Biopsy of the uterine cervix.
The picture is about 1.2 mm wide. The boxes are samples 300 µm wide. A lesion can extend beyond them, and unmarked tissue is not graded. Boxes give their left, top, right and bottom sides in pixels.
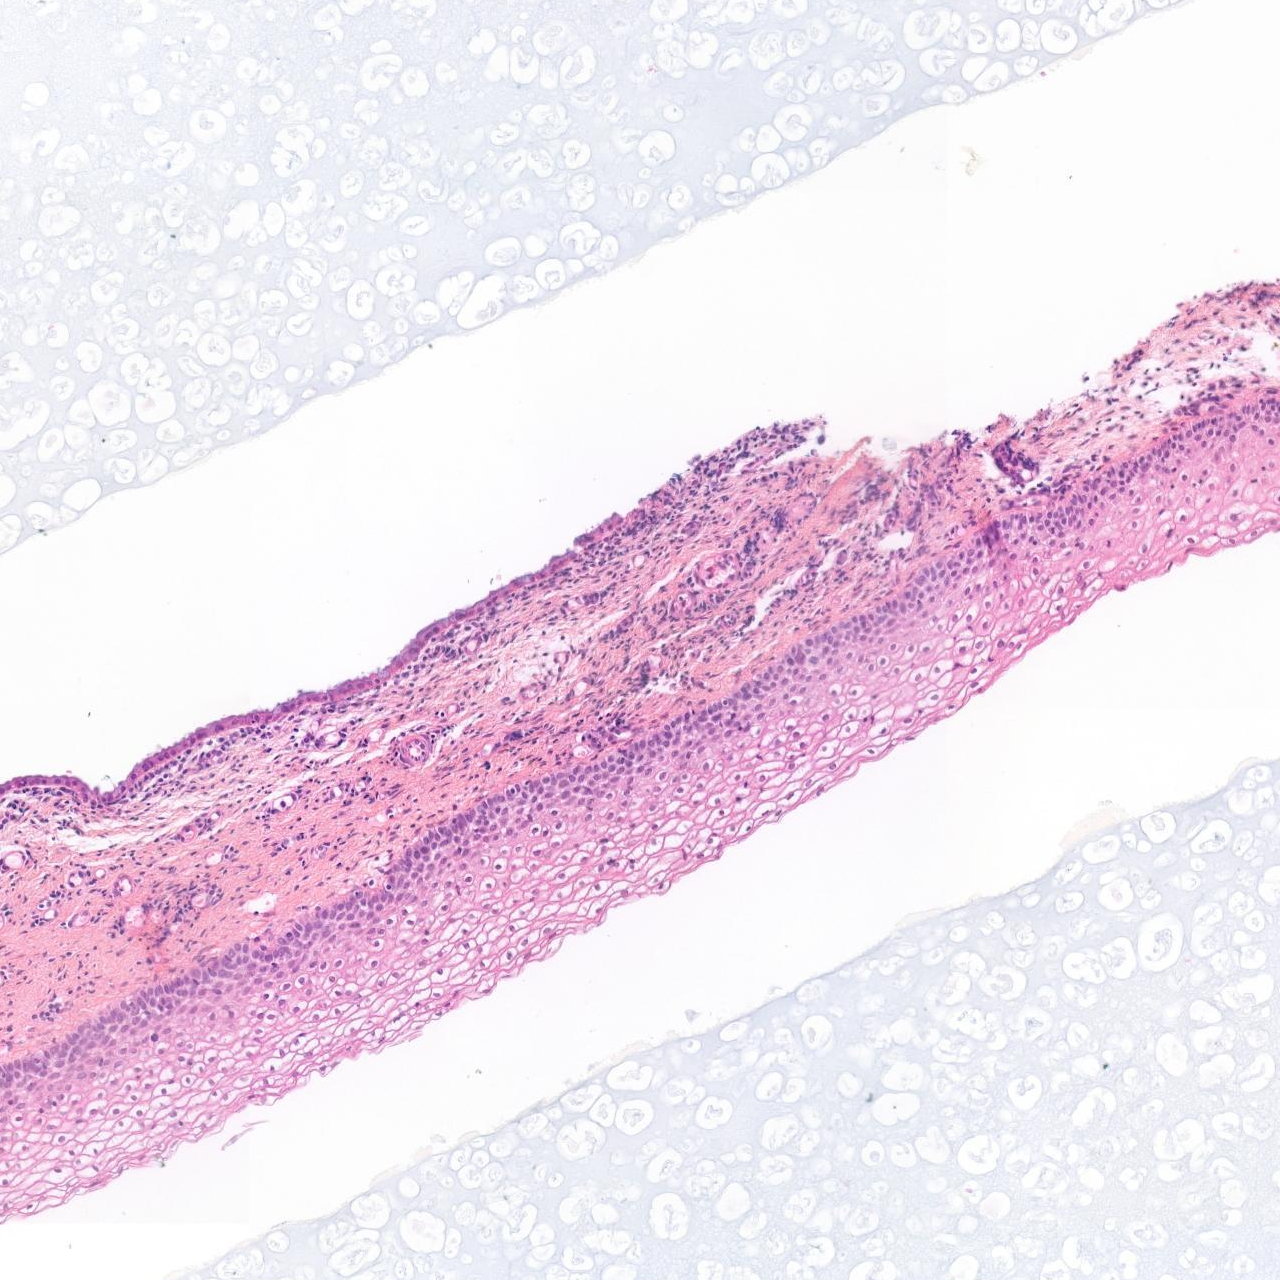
Benign: left=616, top=519, right=926, bottom=828; left=88, top=803, right=398, bottom=1112